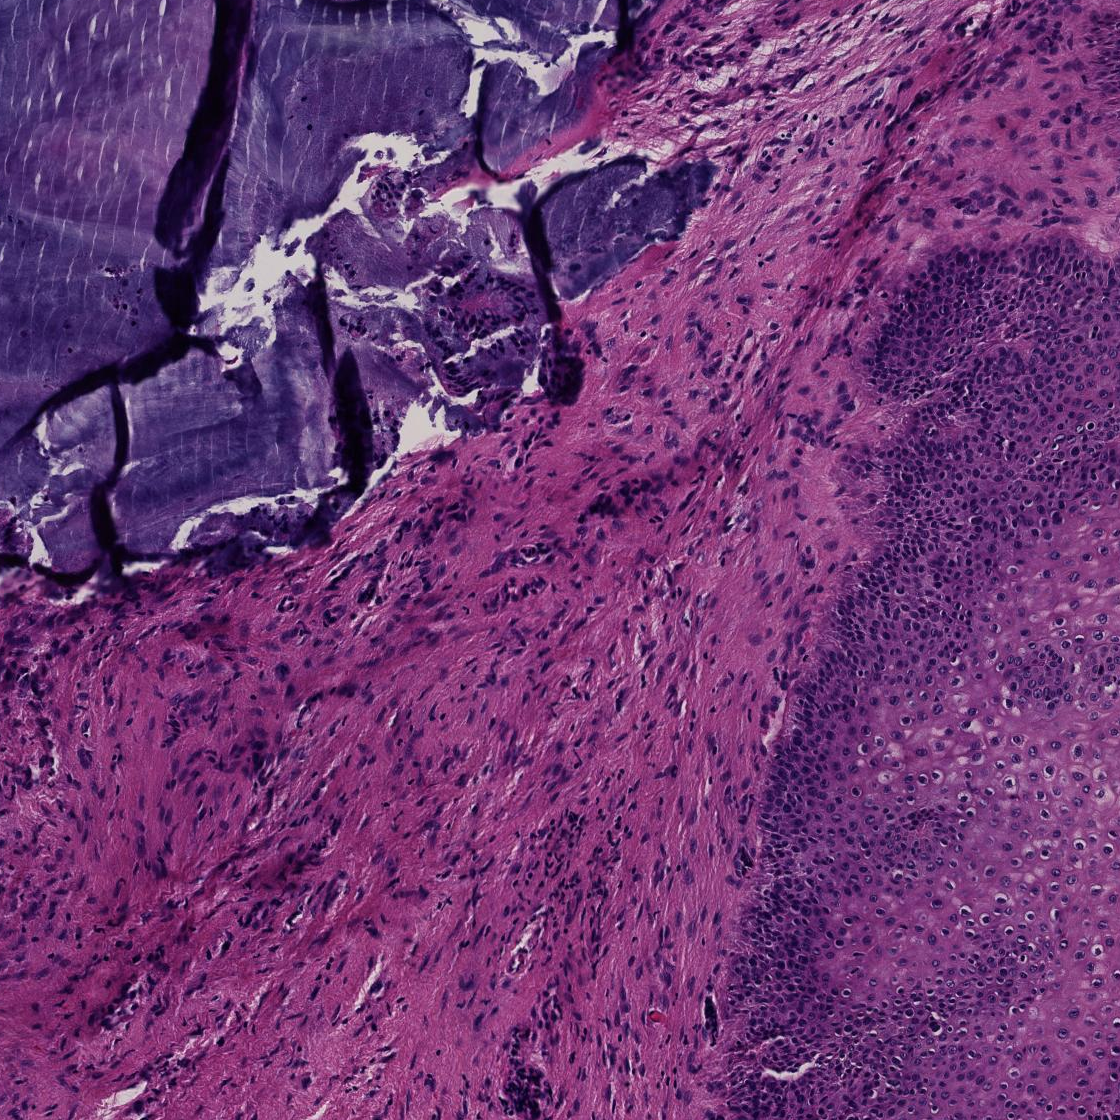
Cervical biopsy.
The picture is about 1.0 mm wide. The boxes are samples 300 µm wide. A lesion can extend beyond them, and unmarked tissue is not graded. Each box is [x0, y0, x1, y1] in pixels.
Low-grade squamous intraepithelial lesion: [603, 588, 935, 919]